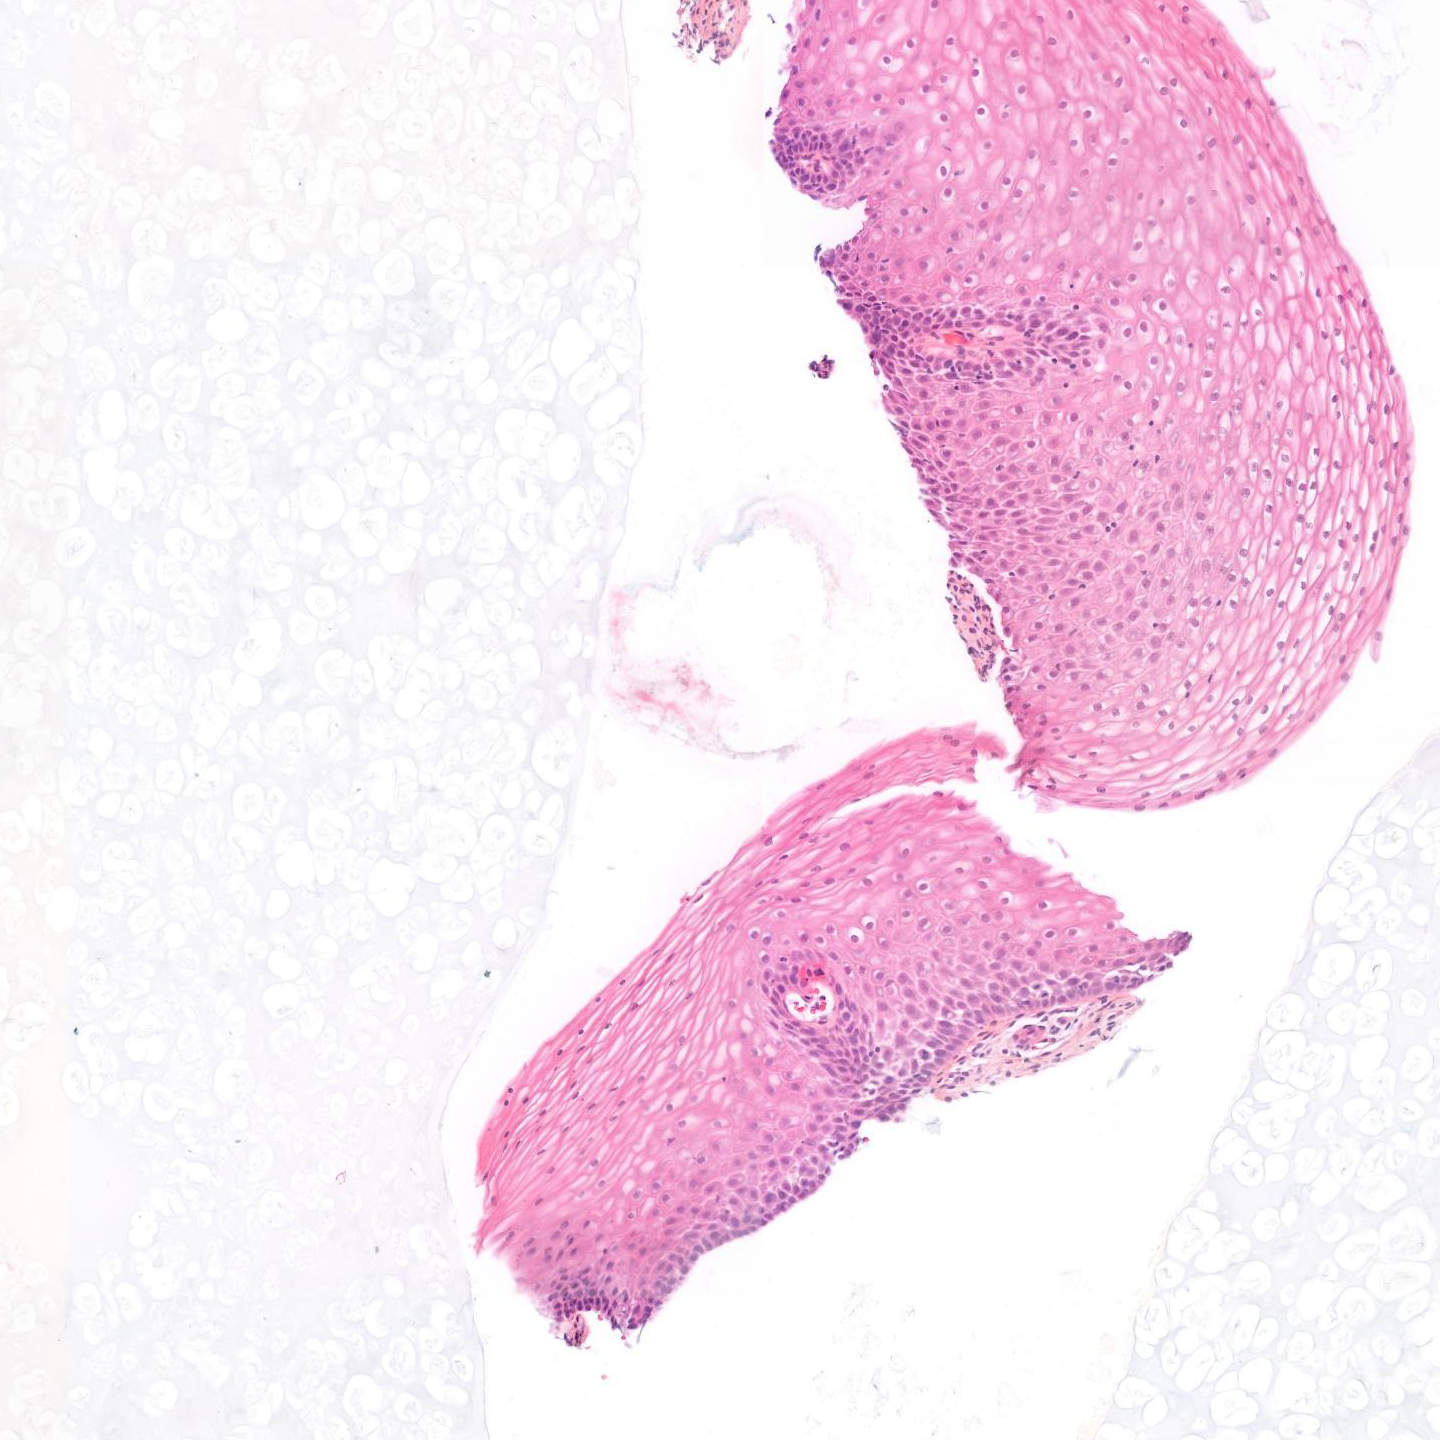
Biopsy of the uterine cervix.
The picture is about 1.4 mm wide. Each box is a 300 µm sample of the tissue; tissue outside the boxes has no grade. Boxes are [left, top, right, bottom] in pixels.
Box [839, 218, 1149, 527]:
Benign.
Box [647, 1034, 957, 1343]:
Benign.